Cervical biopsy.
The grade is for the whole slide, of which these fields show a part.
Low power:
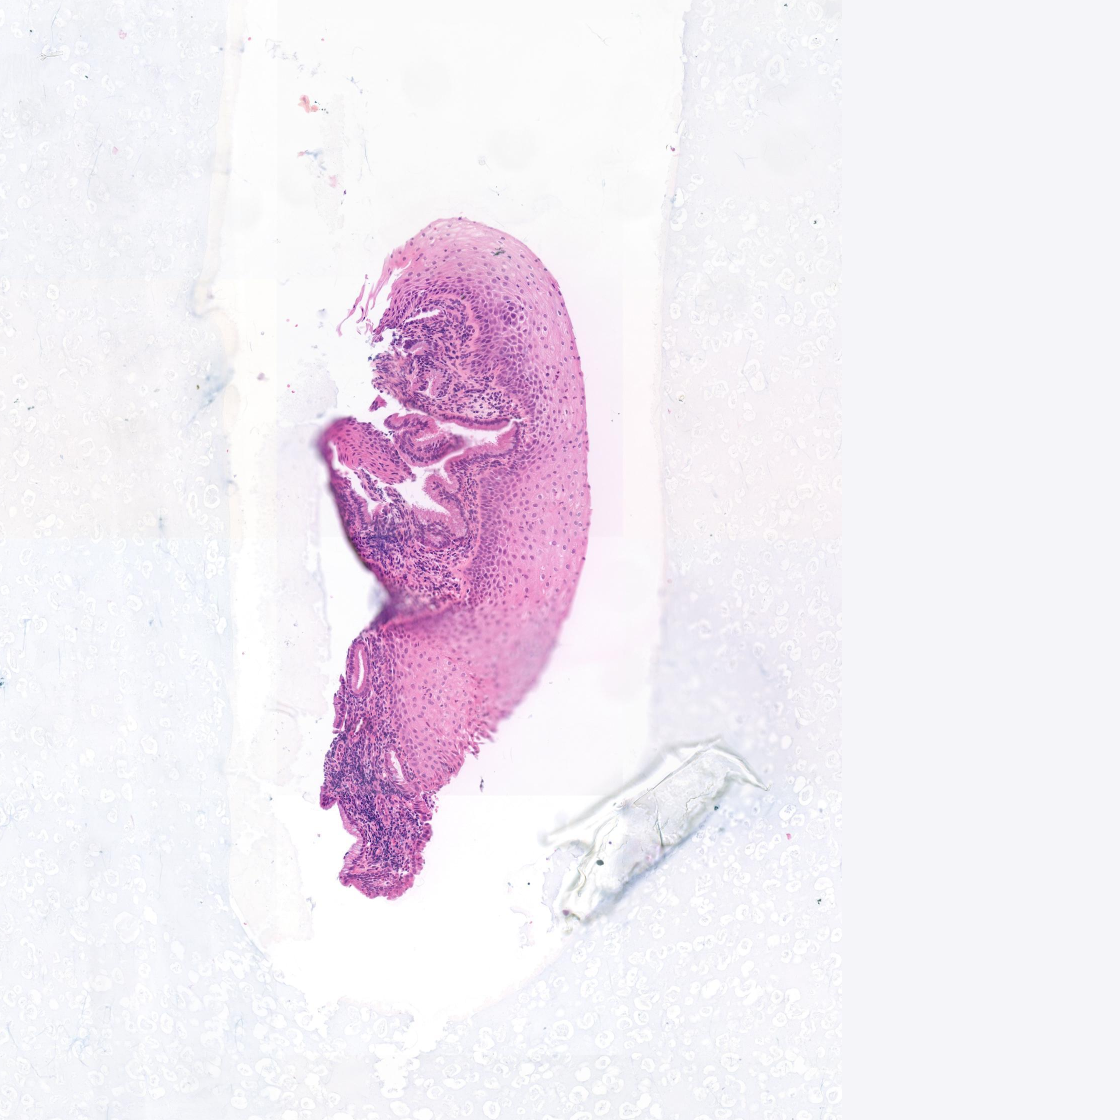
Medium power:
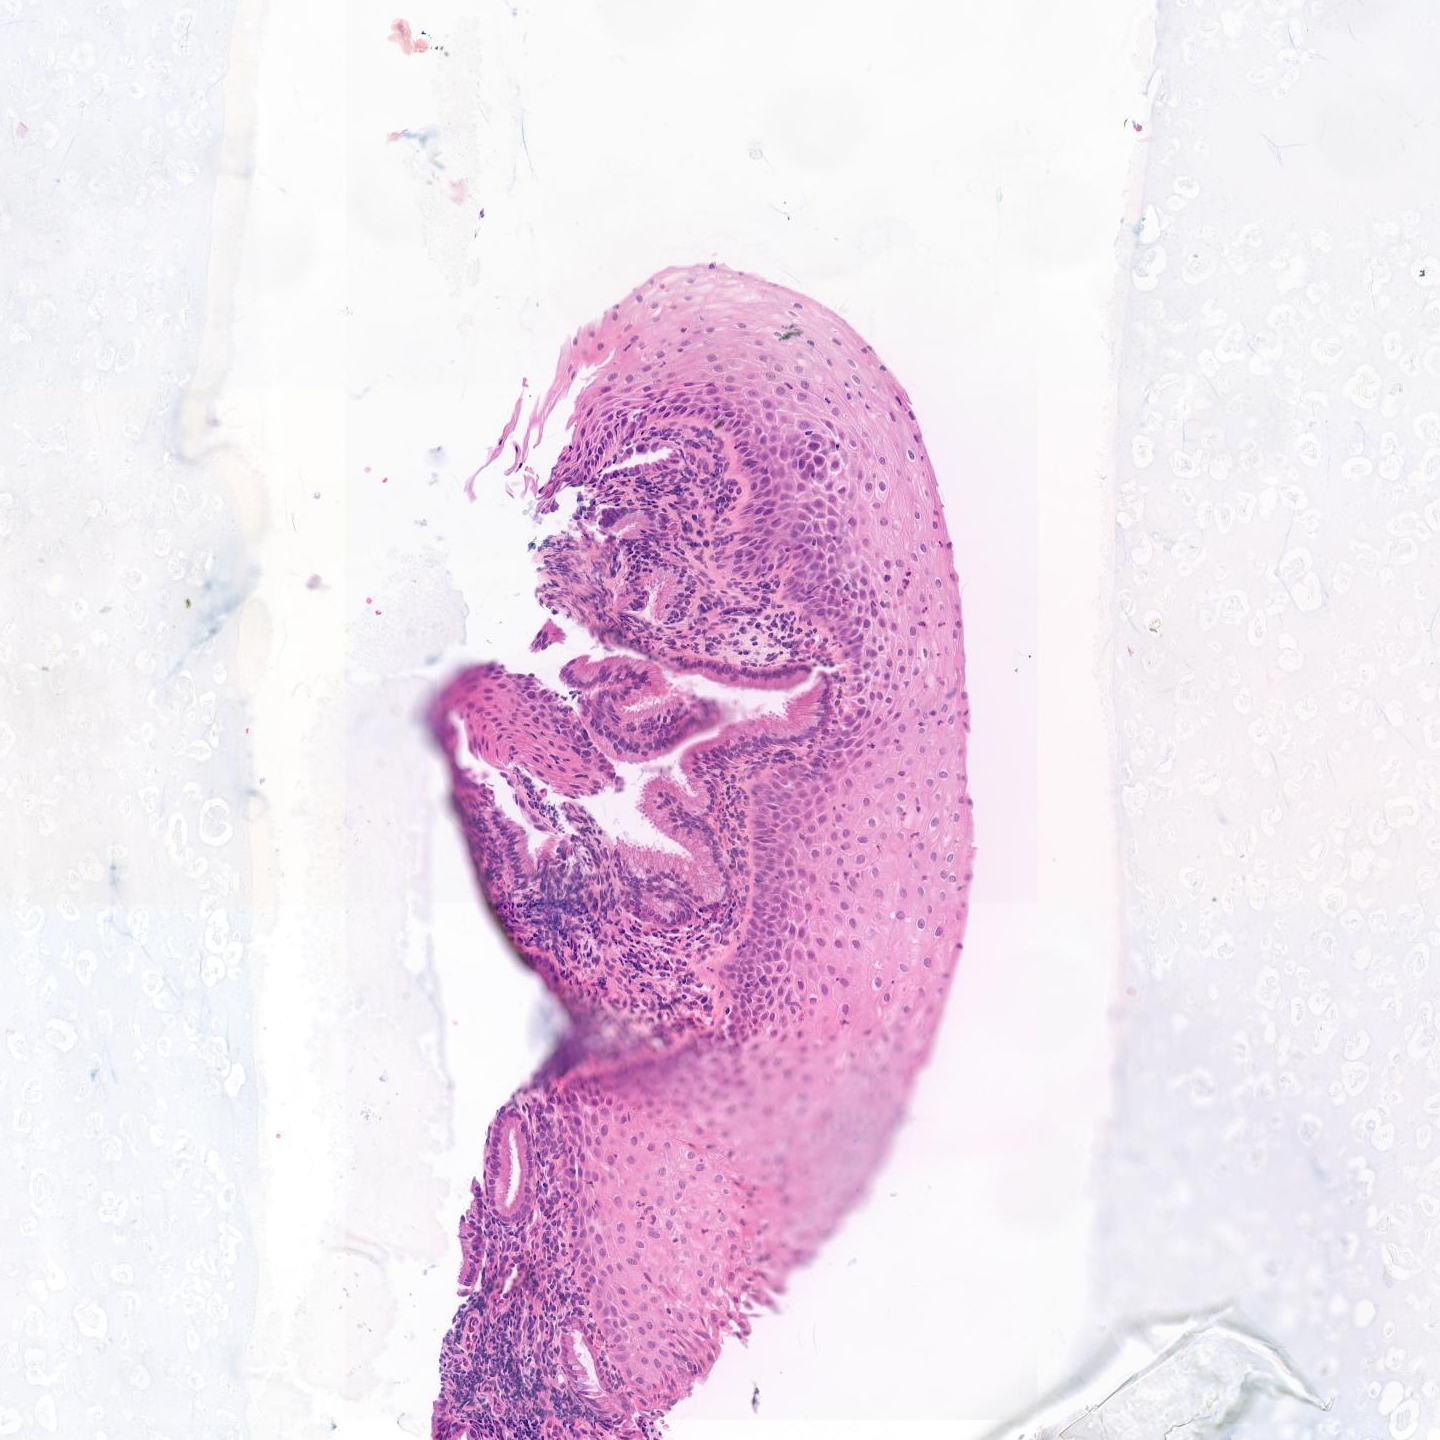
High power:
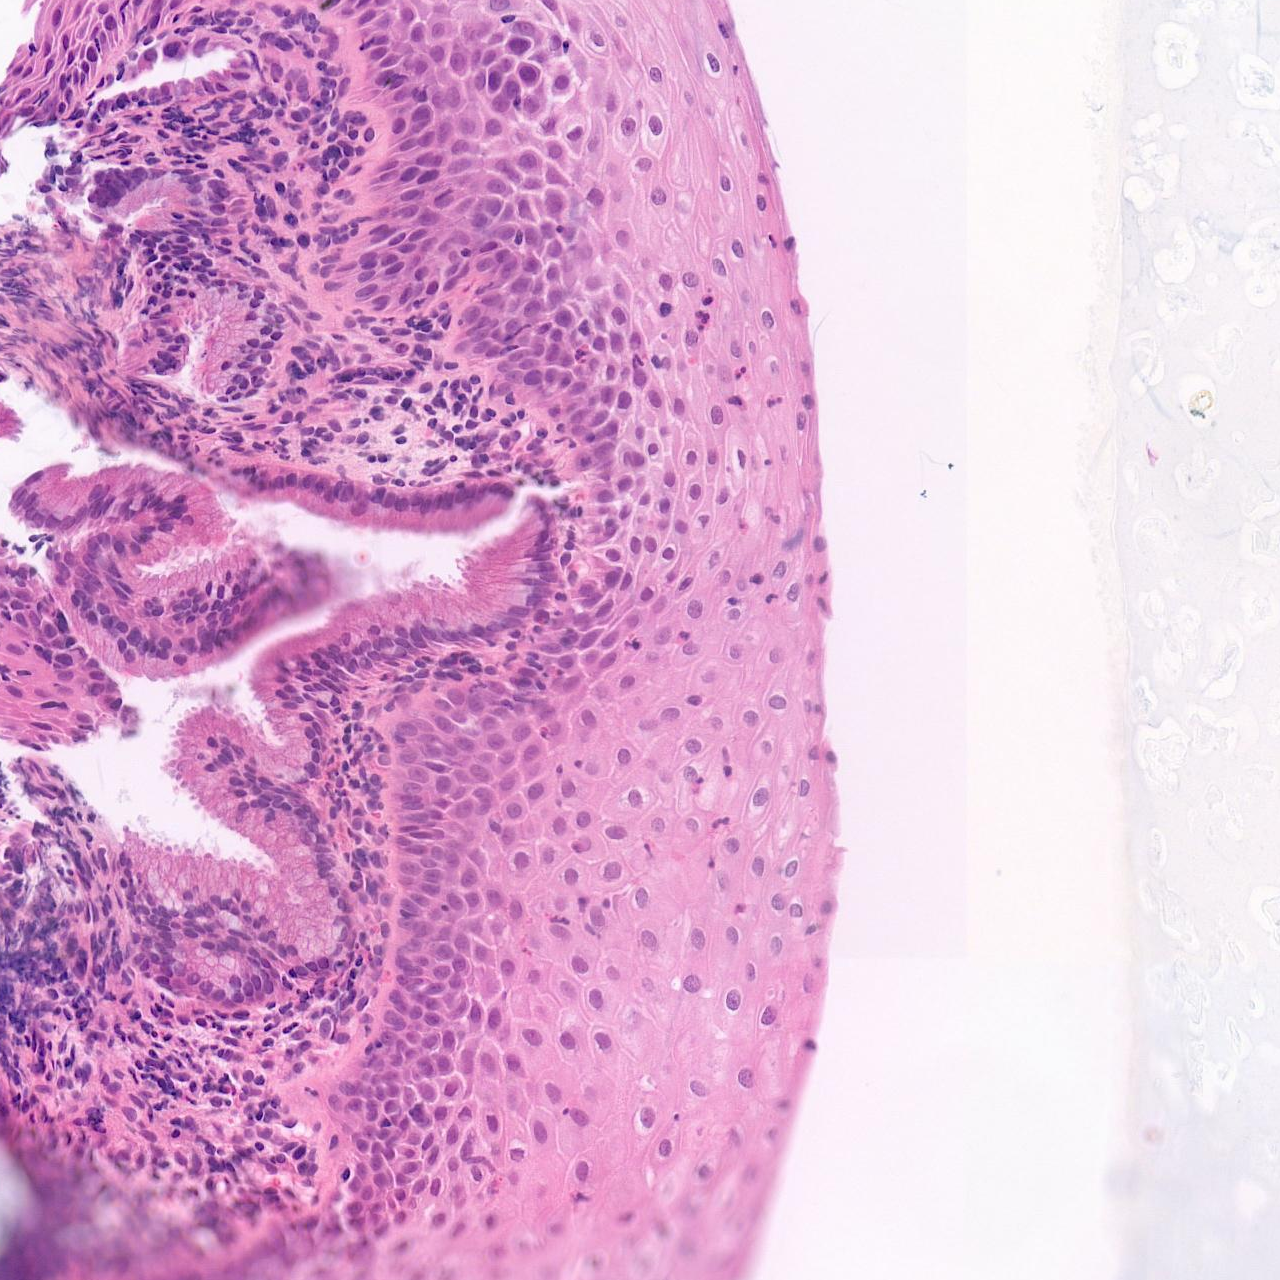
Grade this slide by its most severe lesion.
Slide grade: benign.